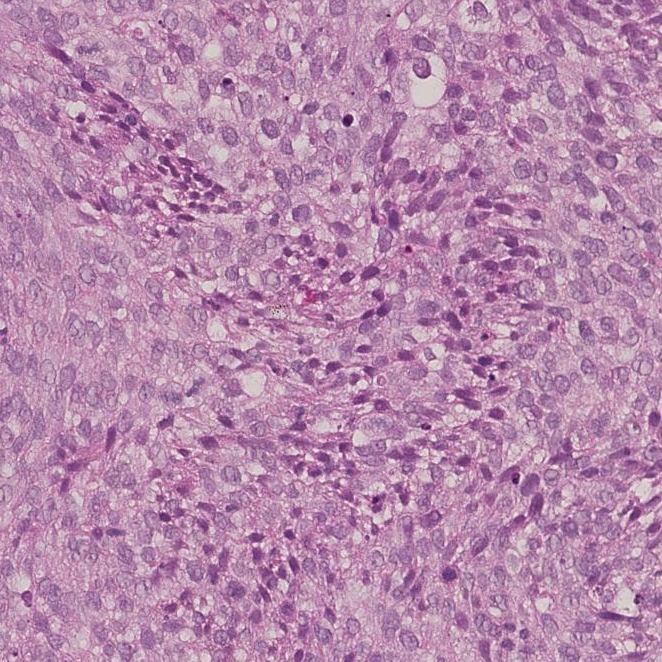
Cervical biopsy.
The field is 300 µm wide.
Invasive cancer (squamous carcinoma).